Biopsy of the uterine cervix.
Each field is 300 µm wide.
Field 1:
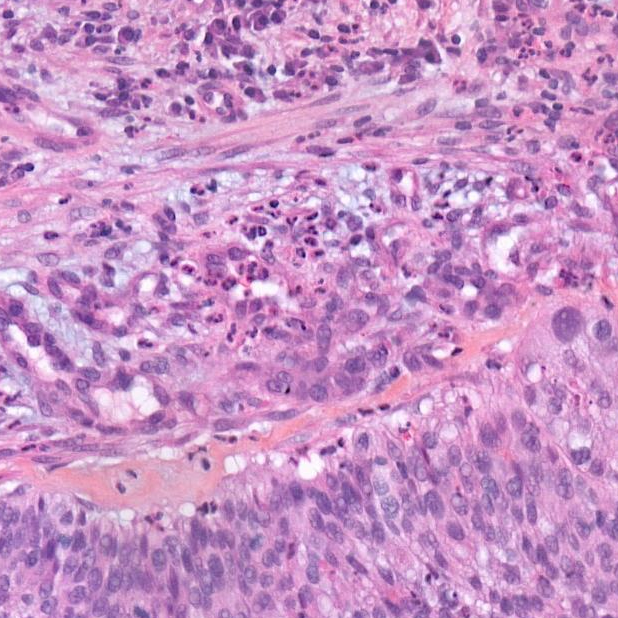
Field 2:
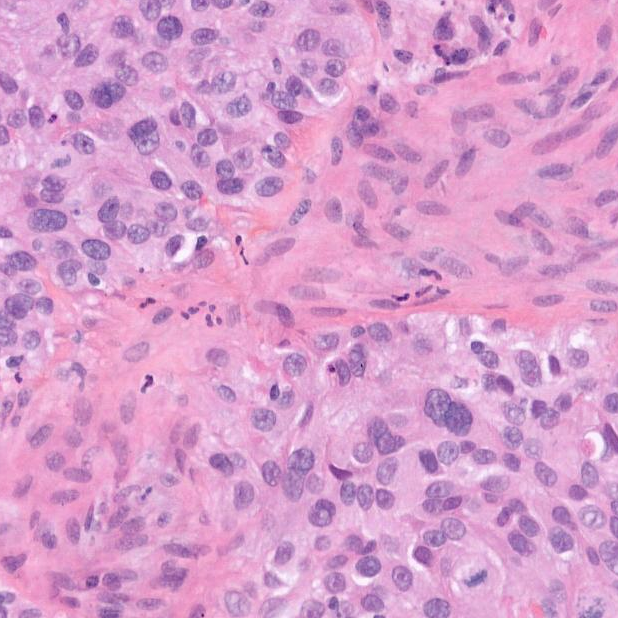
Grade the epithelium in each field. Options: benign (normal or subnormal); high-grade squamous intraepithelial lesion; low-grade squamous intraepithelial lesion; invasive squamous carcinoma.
Field 1: invasive squamous carcinoma.
Field 2: invasive squamous carcinoma.